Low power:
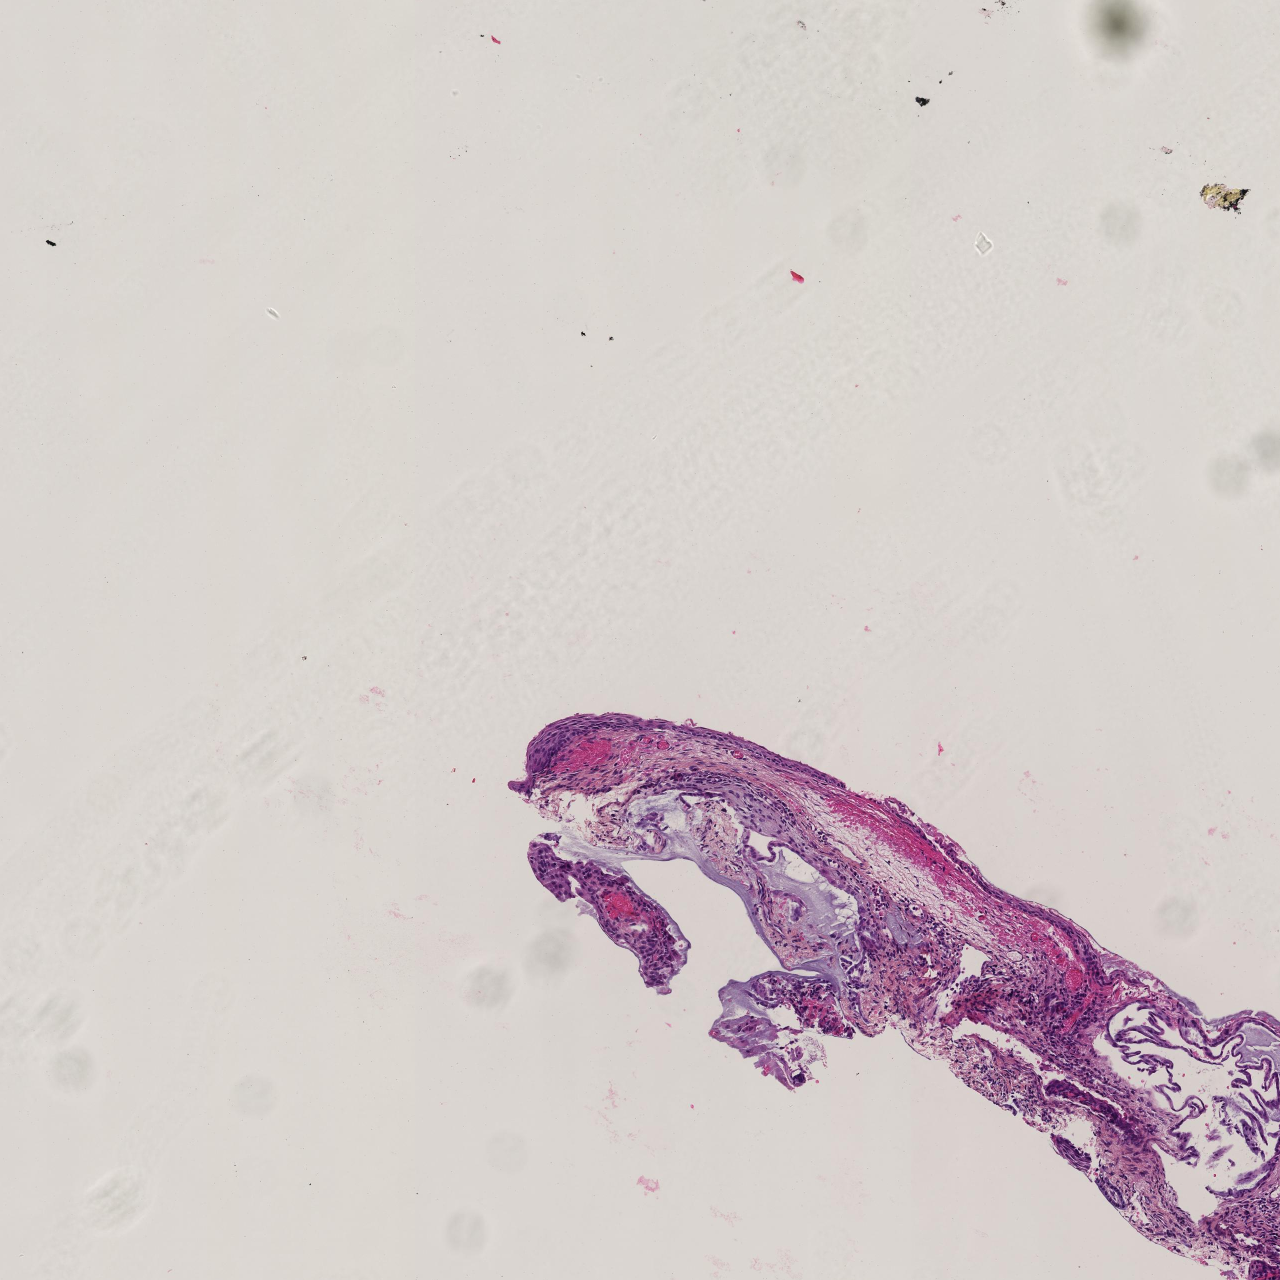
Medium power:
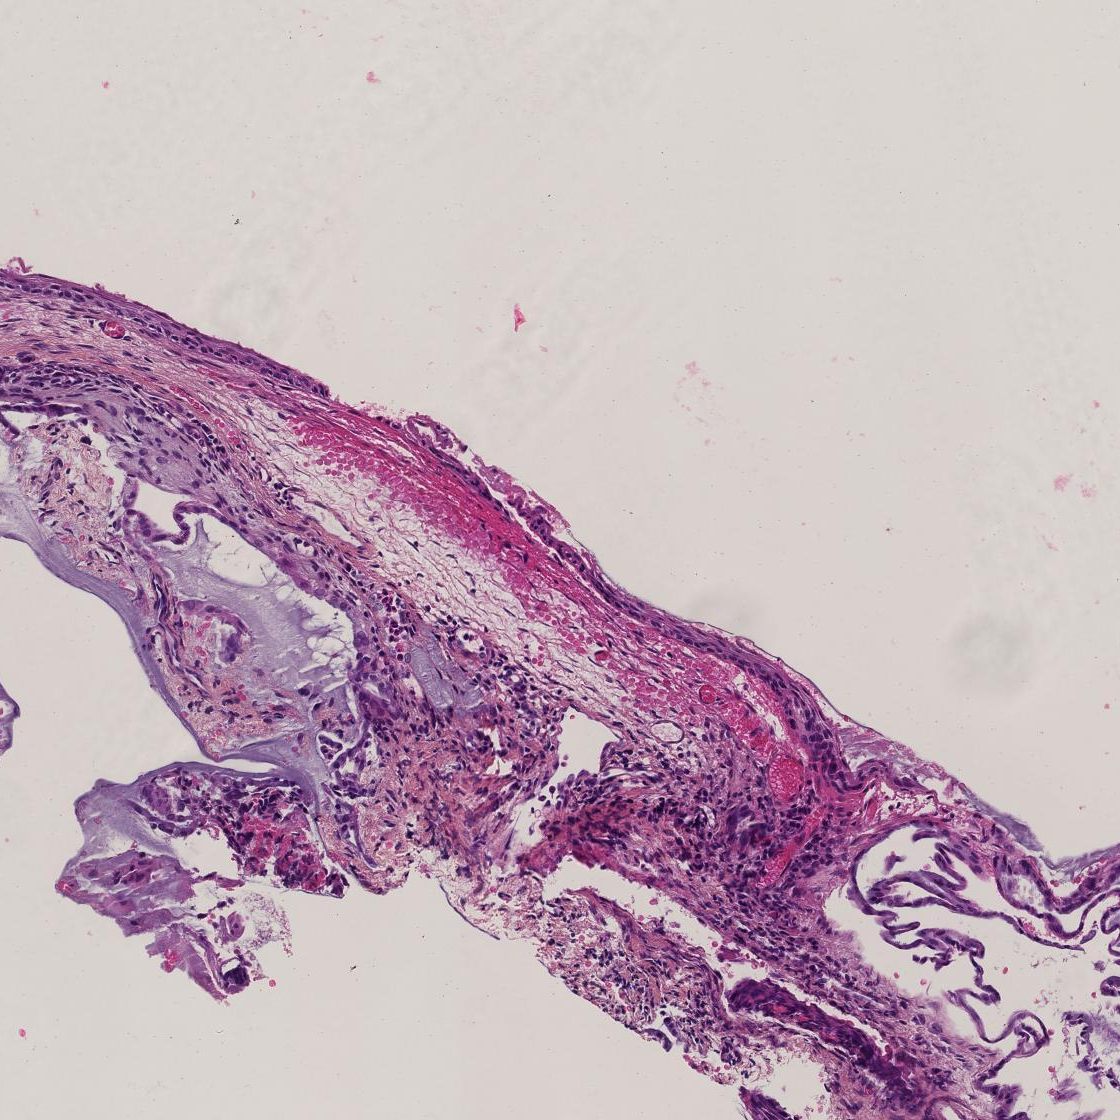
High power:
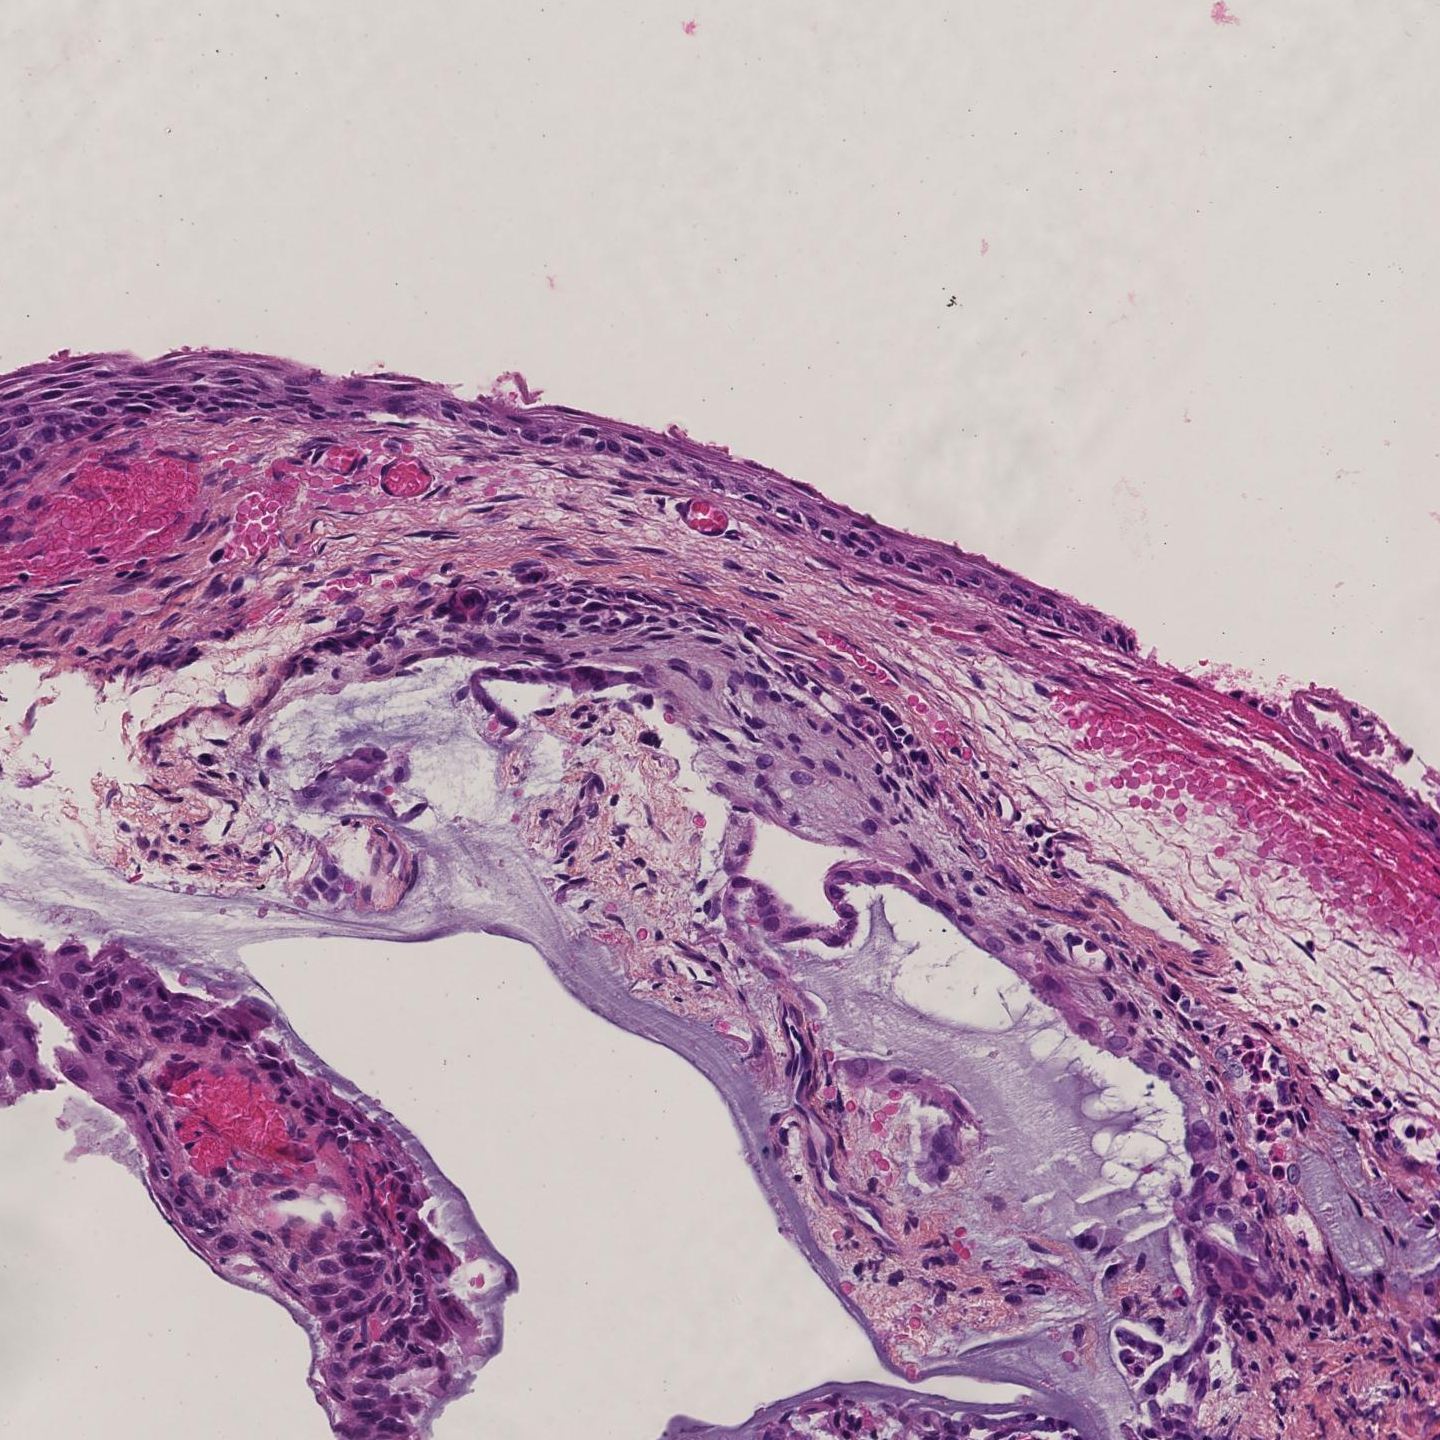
Cervical biopsy.
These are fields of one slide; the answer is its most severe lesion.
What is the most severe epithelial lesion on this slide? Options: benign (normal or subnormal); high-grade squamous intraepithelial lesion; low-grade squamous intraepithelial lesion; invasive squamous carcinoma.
Benign (normal or subnormal).